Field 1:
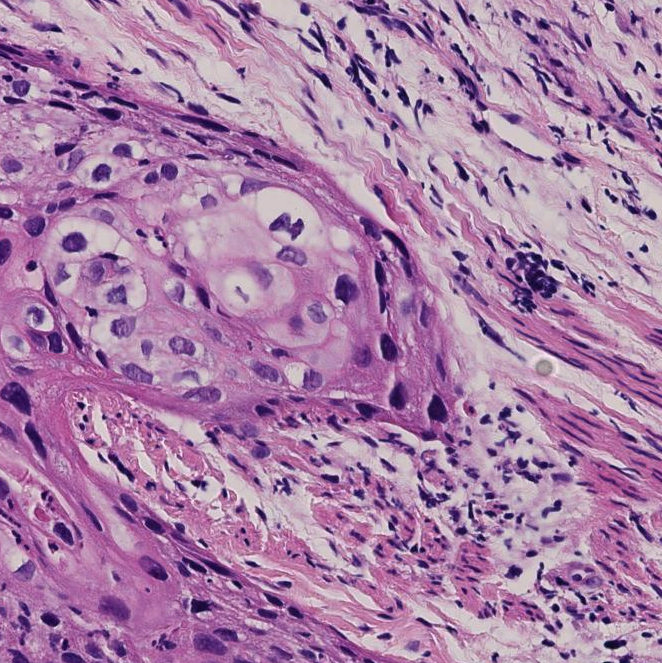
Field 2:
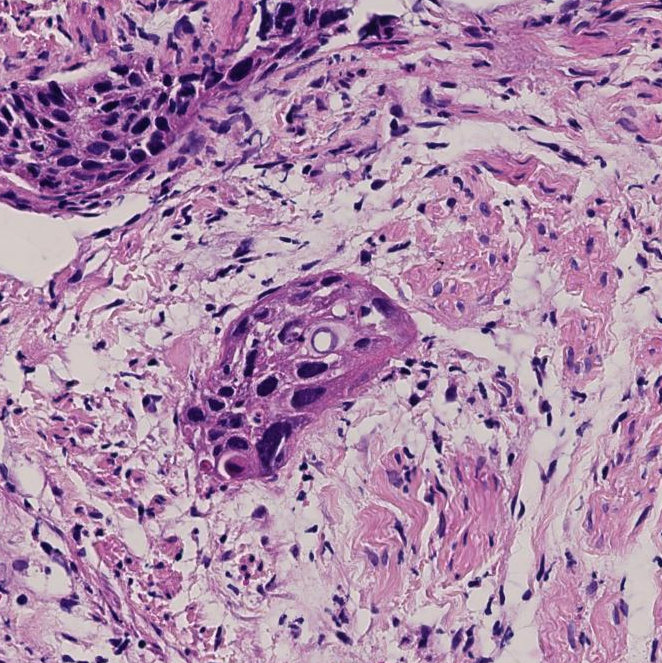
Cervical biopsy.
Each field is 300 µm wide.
Field 1: invasive squamous carcinoma.
Field 2: invasive squamous carcinoma.